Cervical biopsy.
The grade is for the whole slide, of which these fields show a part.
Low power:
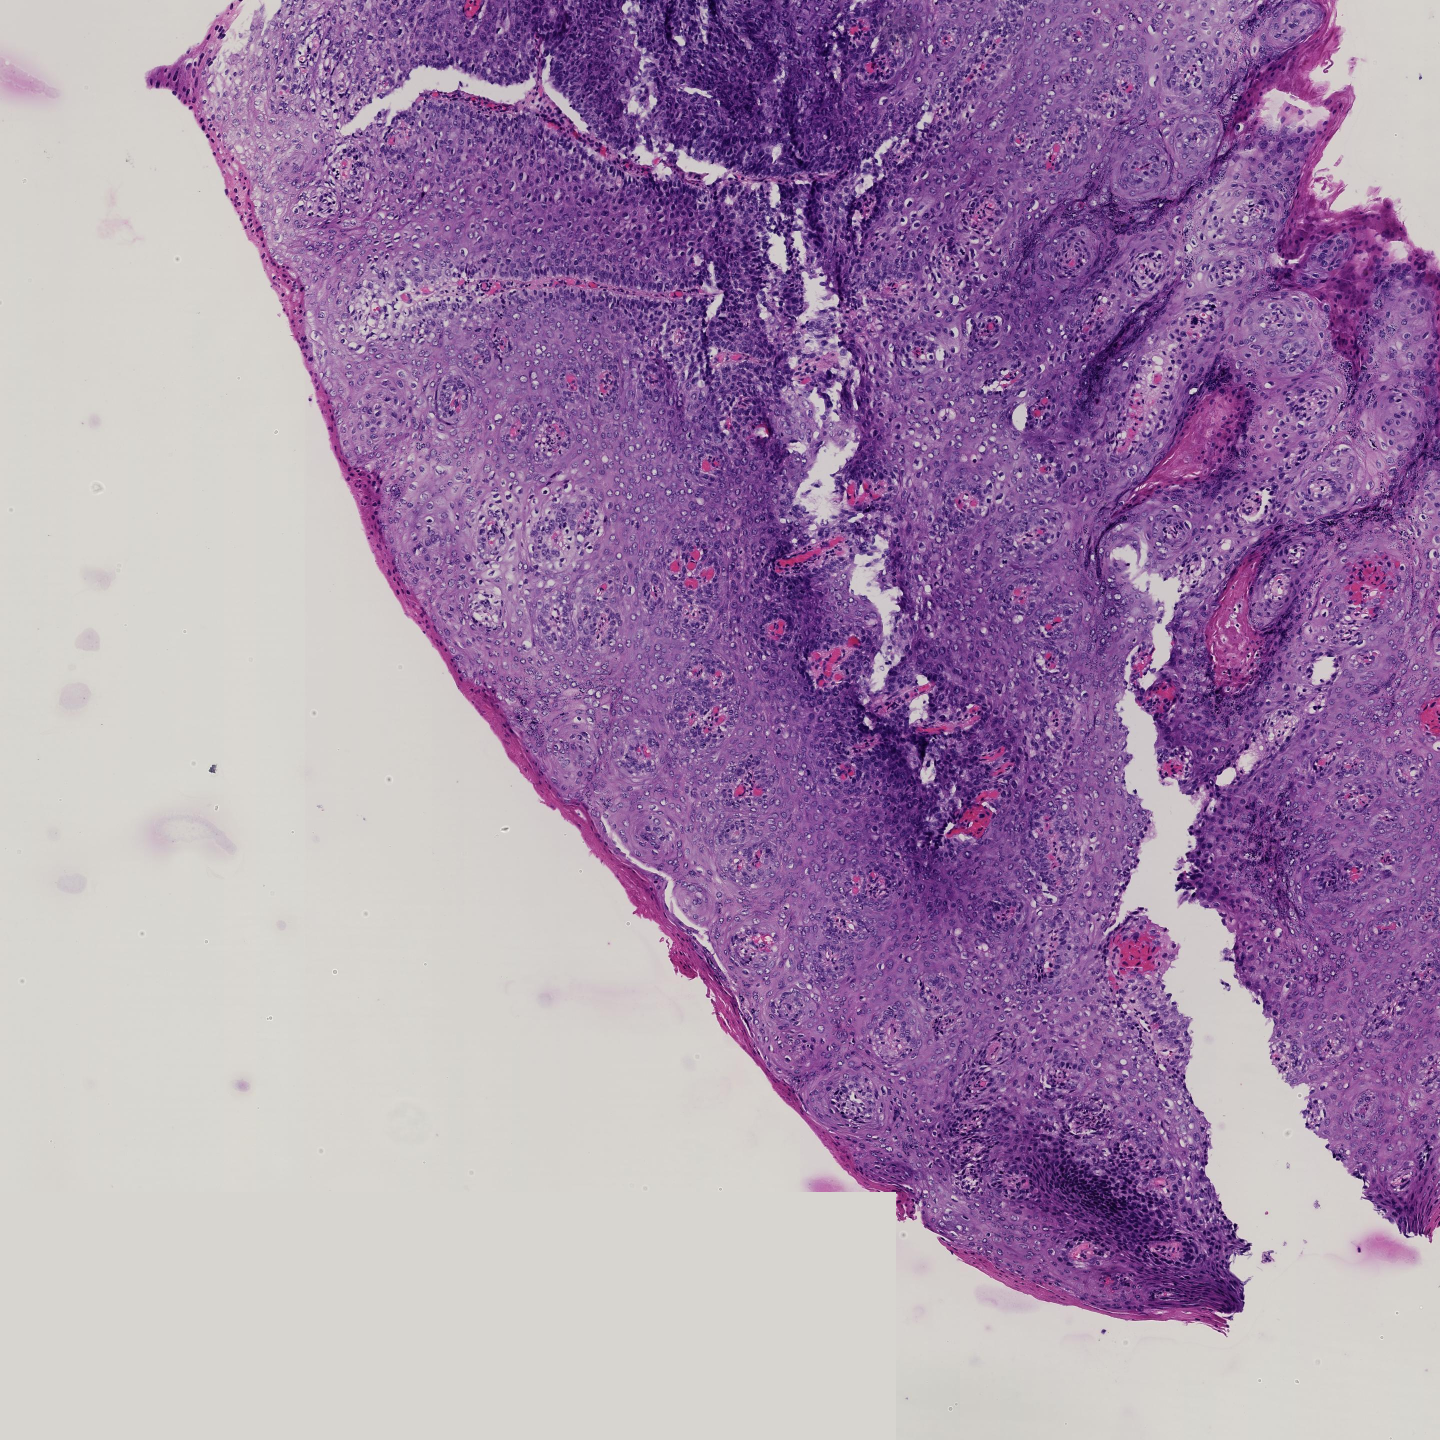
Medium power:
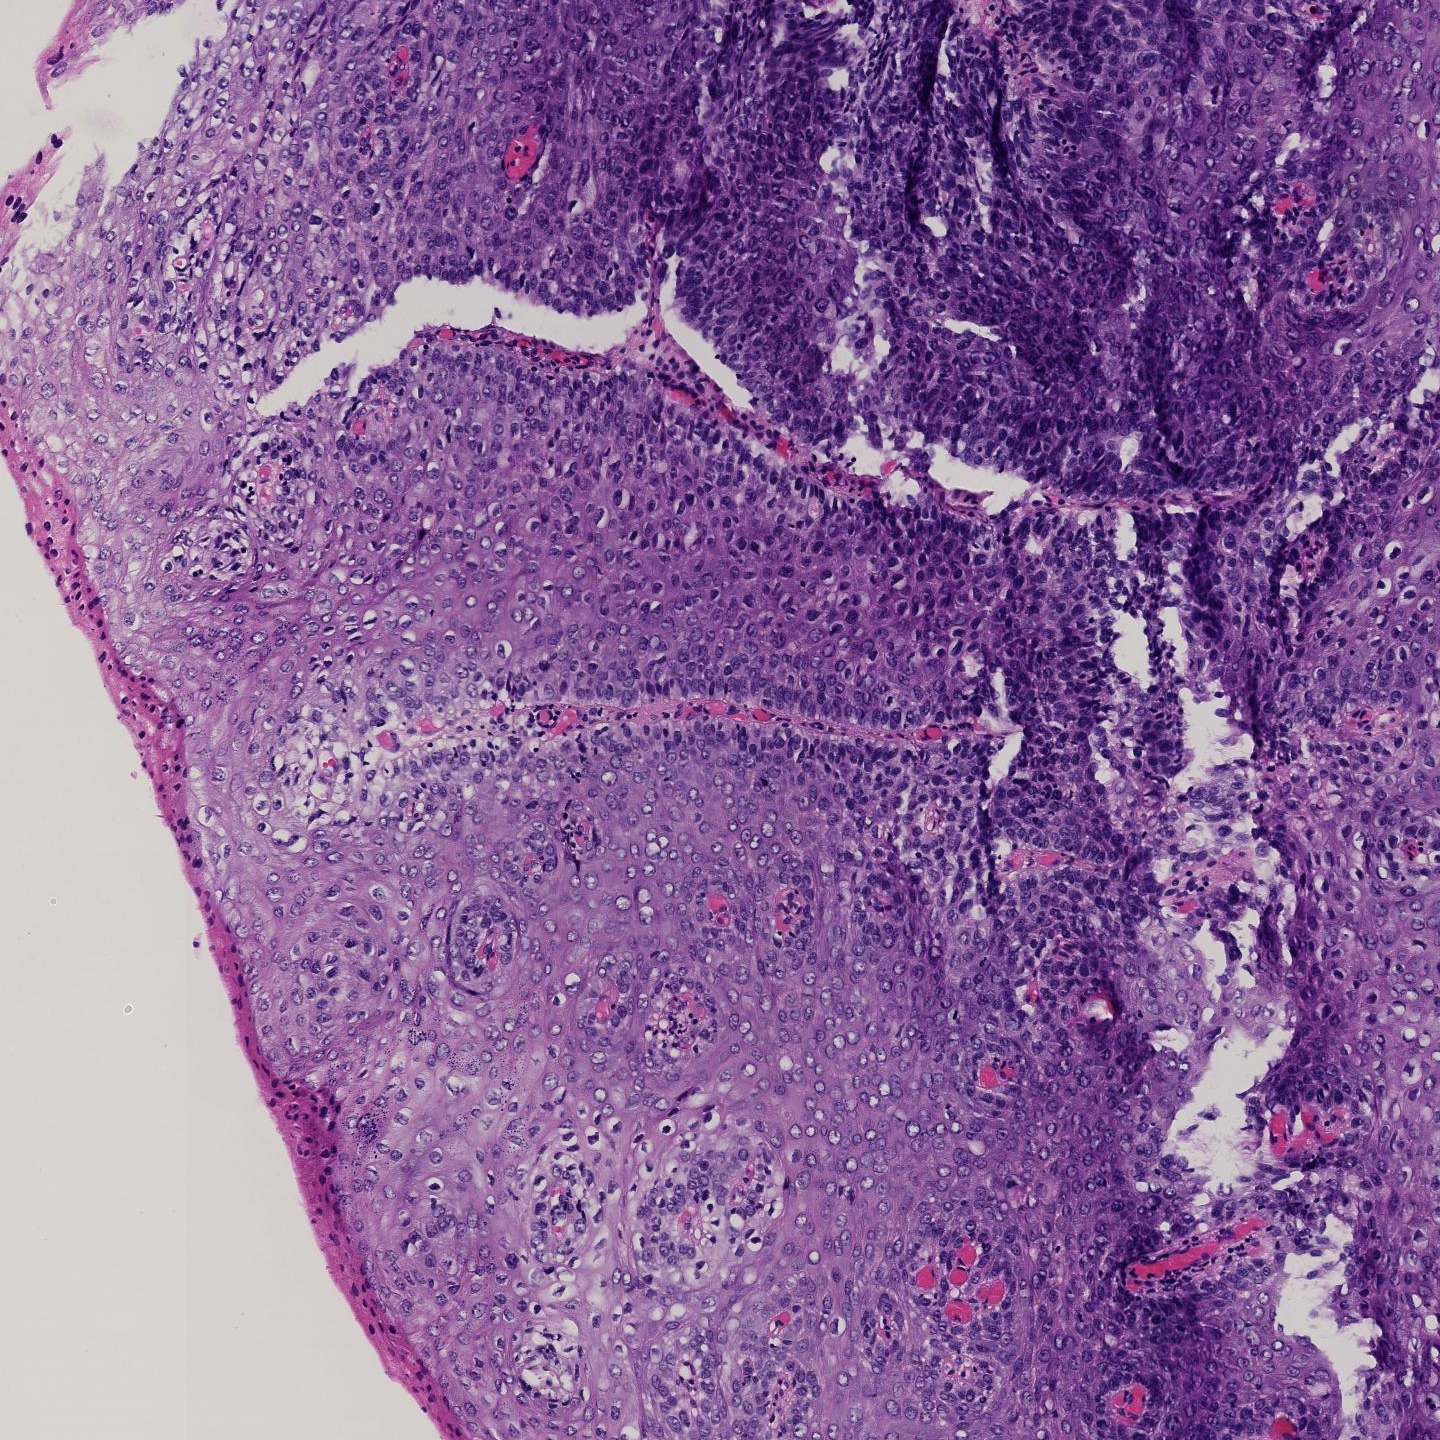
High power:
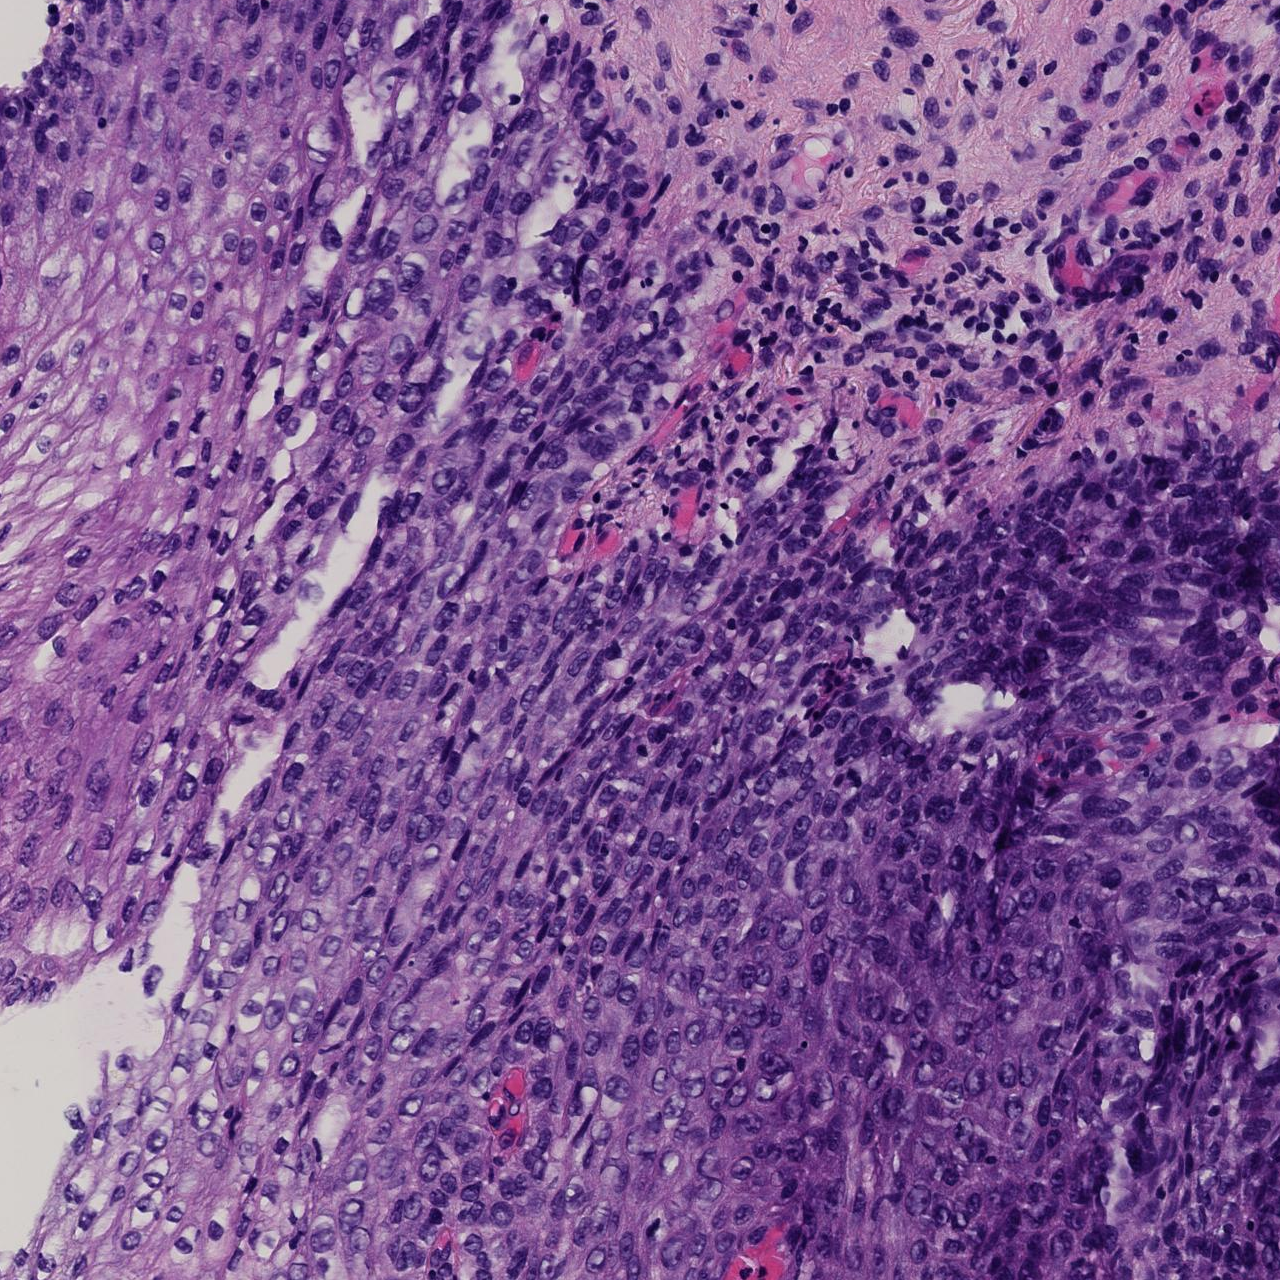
Most severe finding on the slide: high-grade squamous intraepithelial lesion.